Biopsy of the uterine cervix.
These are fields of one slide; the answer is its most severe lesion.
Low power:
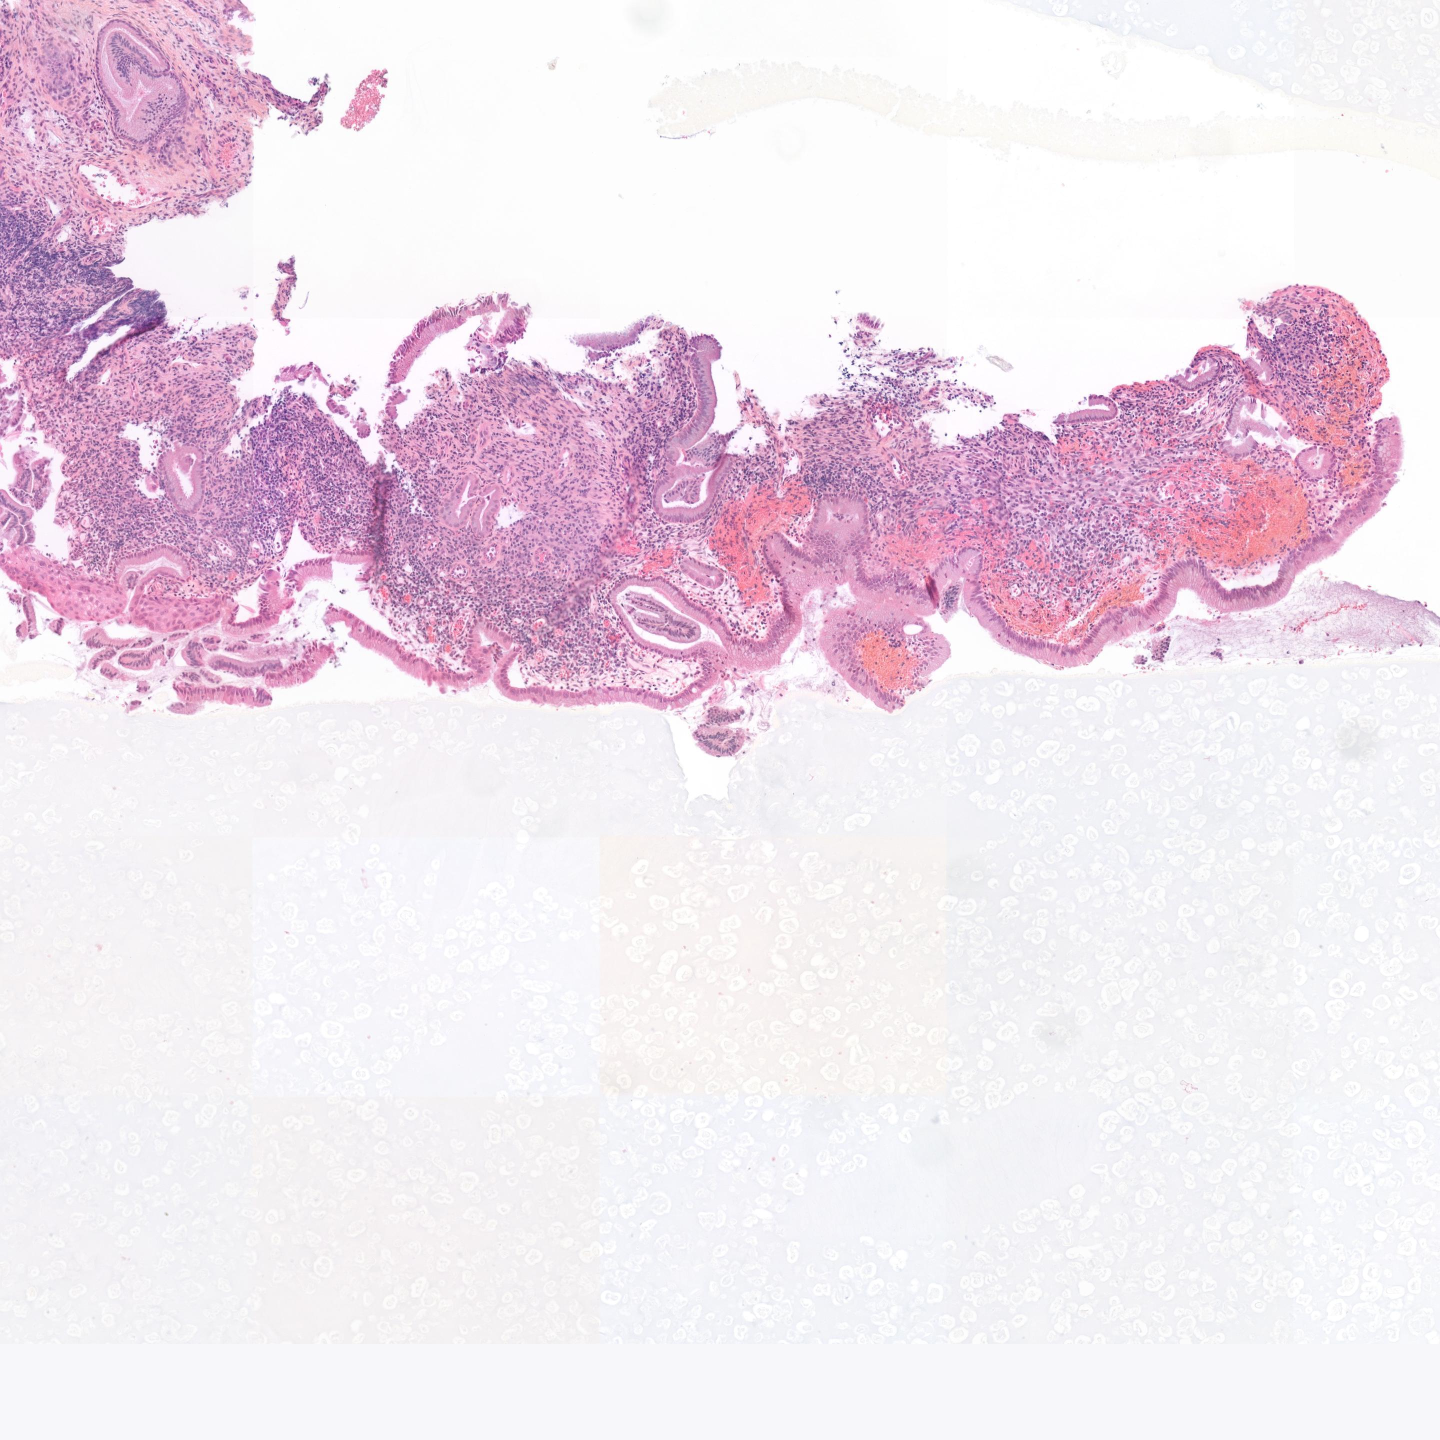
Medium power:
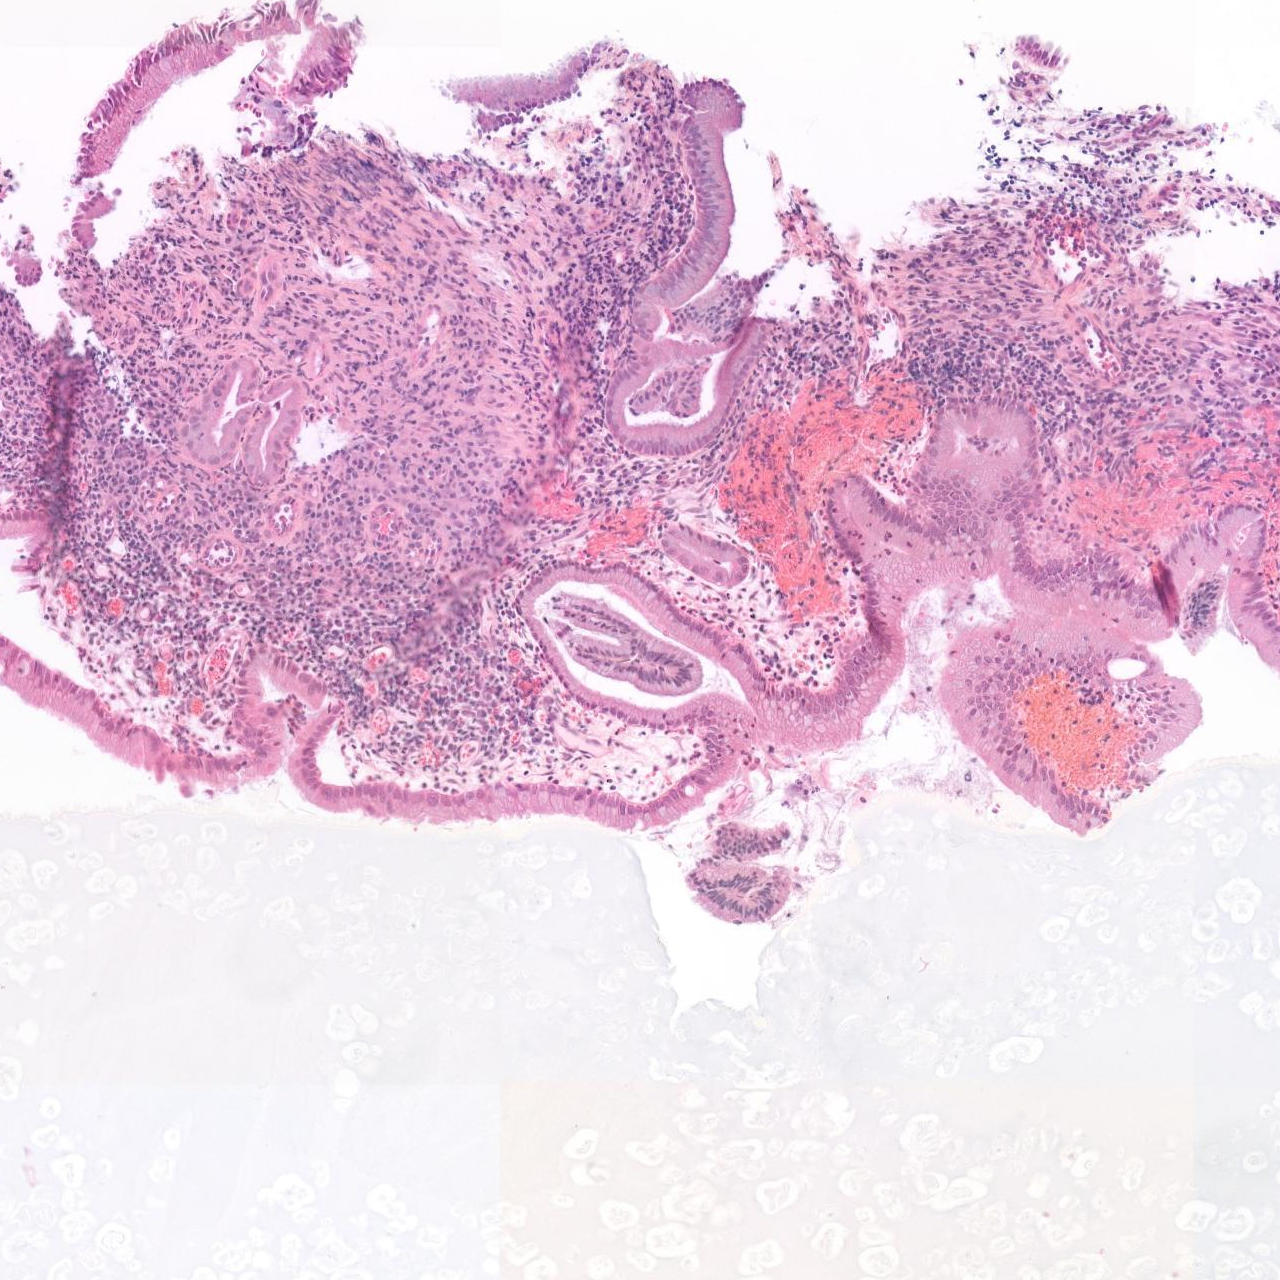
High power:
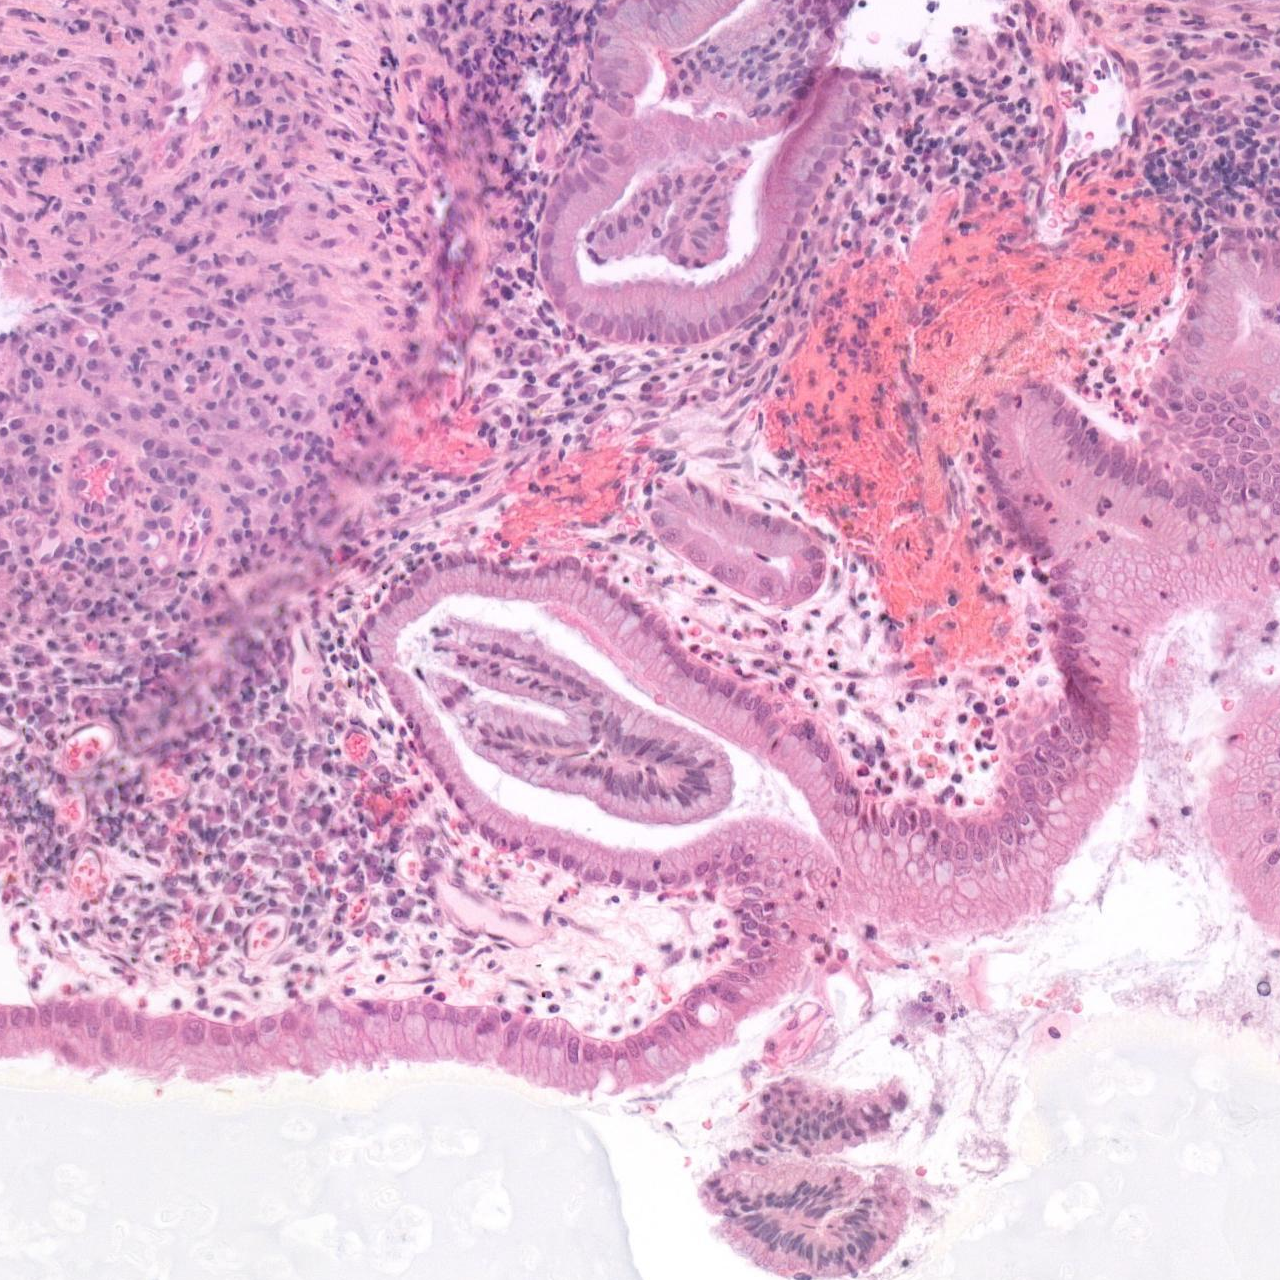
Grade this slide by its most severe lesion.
Most severe finding on the slide: benign (normal or subnormal).